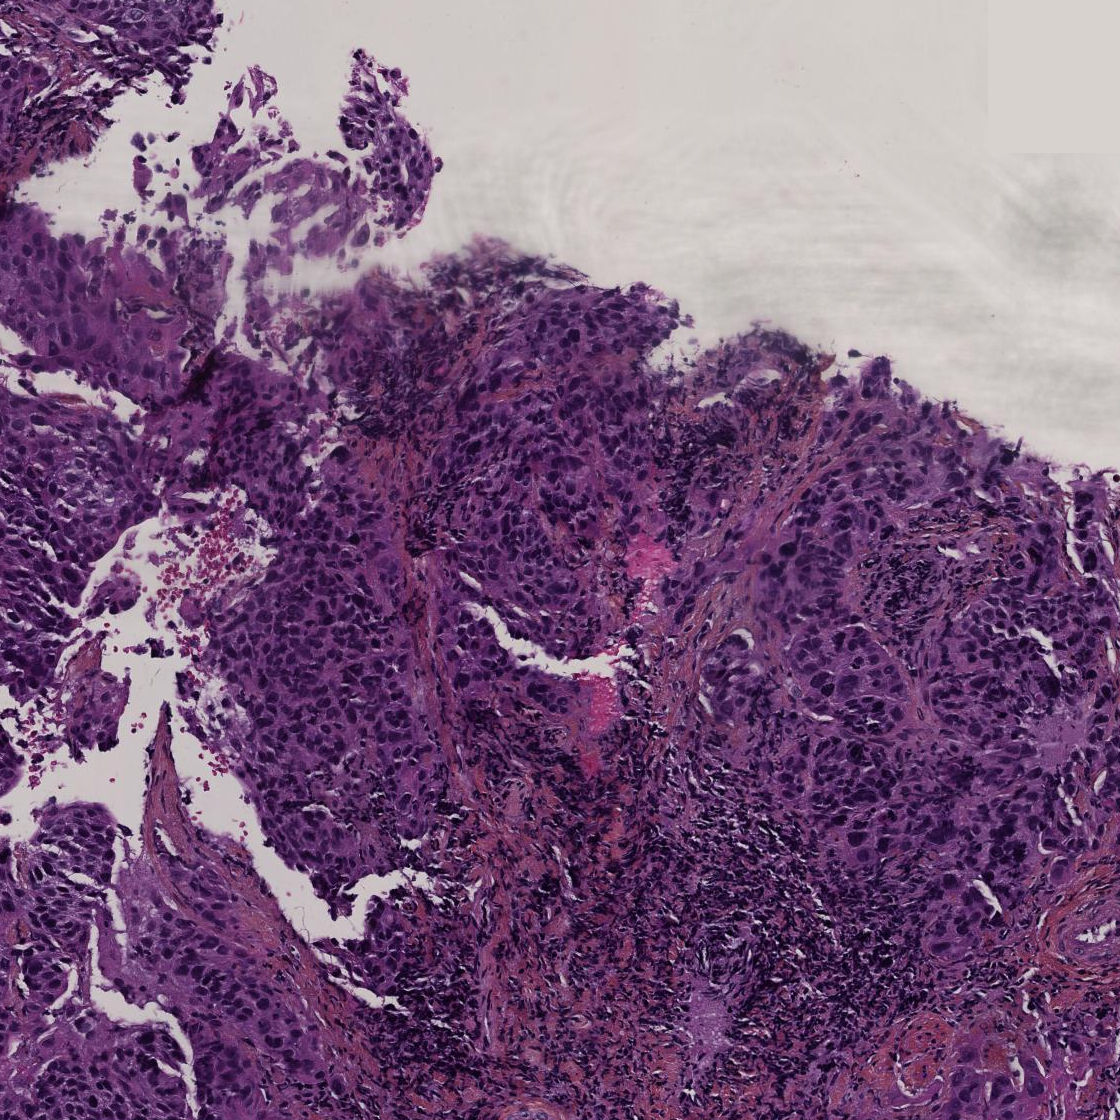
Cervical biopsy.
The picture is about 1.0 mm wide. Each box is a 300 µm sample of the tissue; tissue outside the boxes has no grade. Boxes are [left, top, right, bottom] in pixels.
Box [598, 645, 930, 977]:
Invasive squamous carcinoma.